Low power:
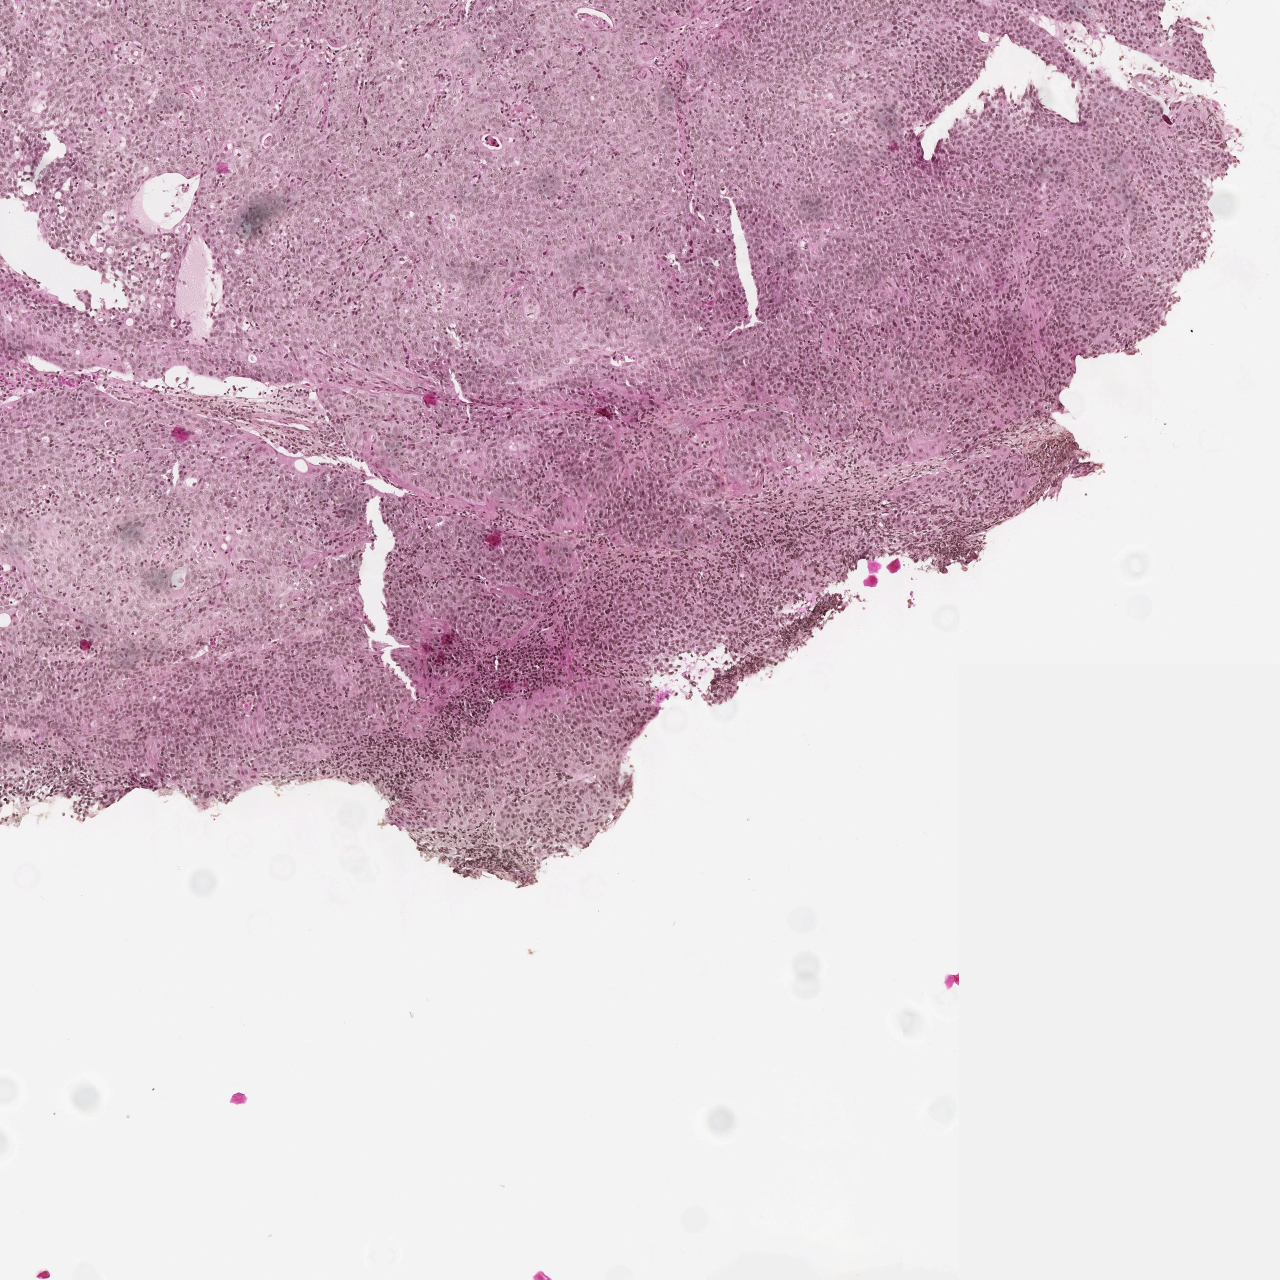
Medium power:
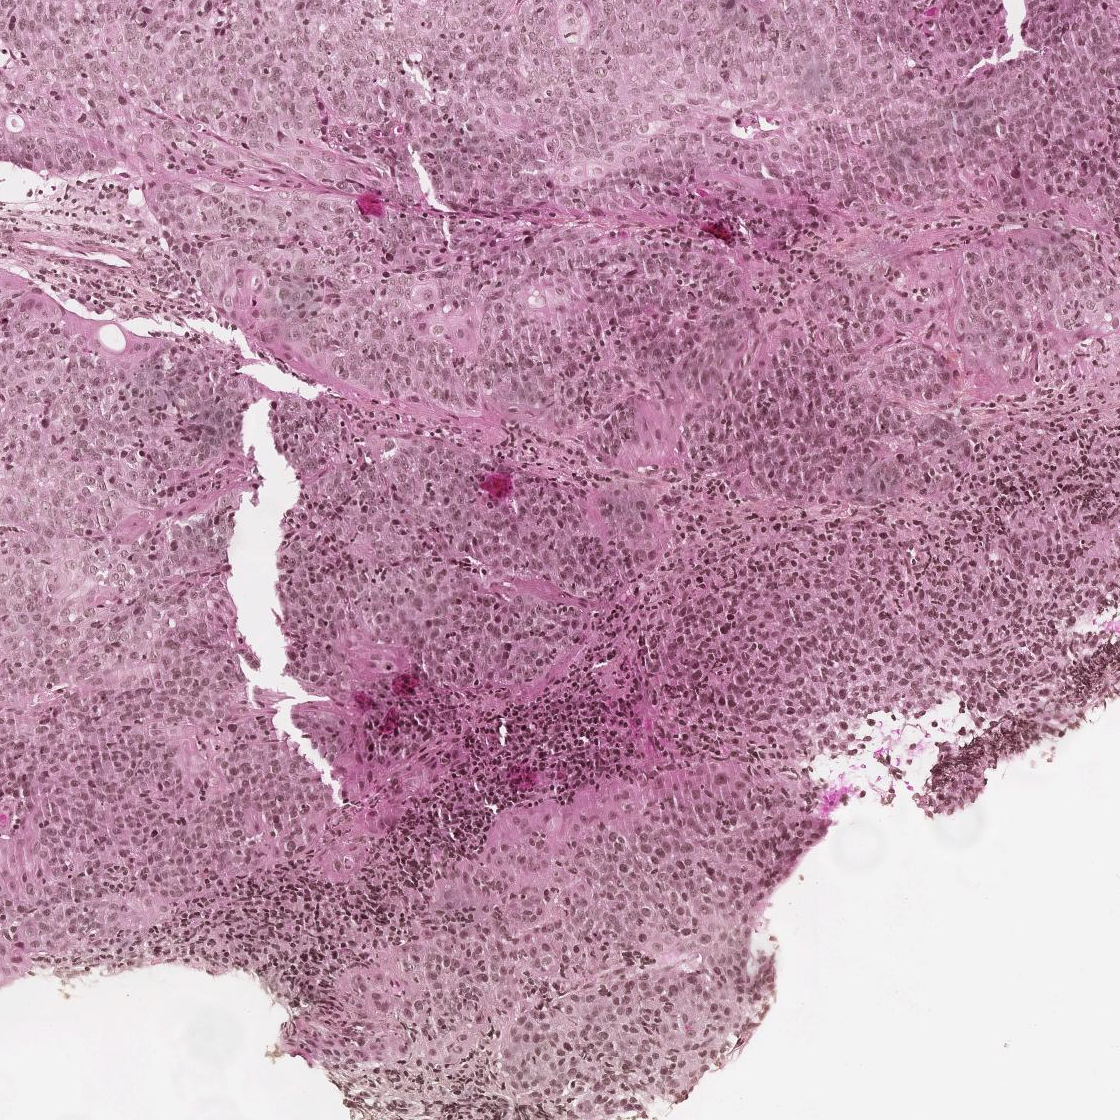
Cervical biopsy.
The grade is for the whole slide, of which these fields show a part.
Invasive squamous carcinoma.